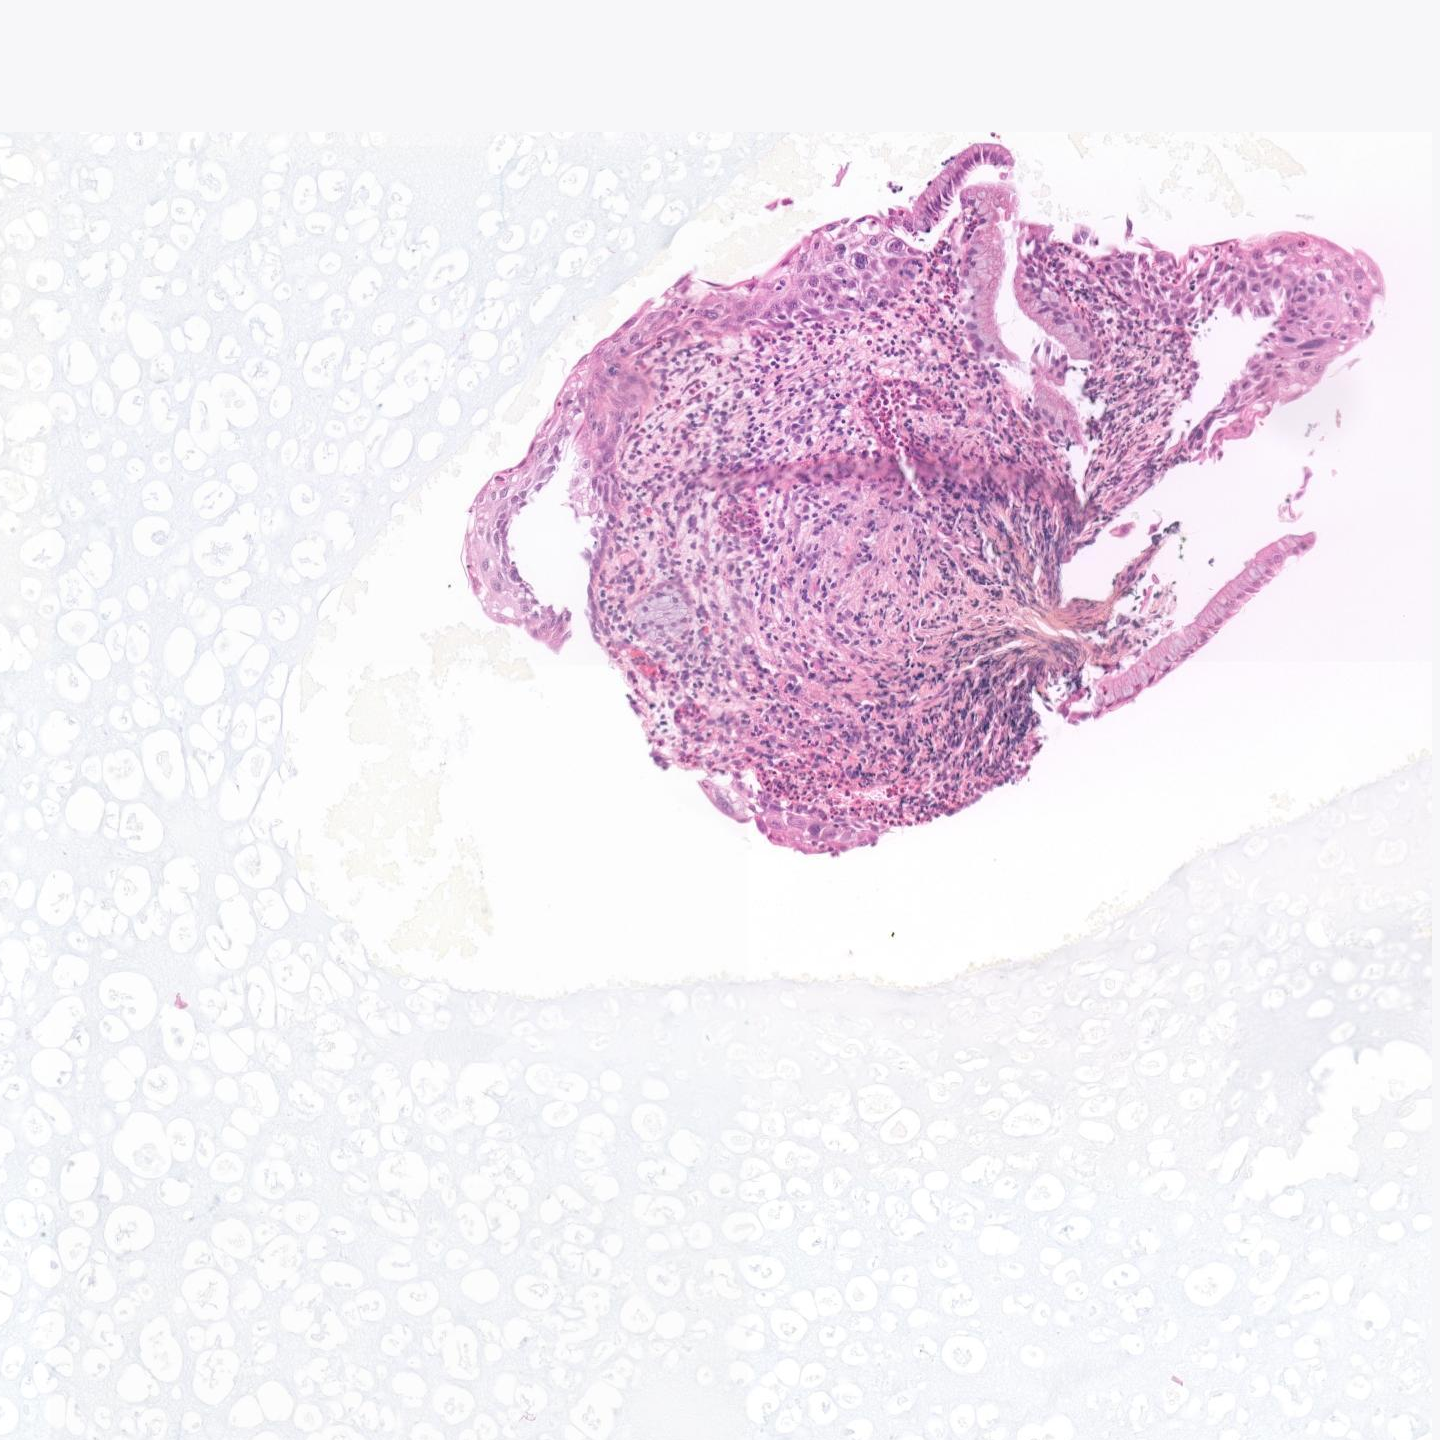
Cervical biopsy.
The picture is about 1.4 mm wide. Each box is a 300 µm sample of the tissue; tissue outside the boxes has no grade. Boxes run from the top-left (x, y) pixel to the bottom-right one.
Low-grade squamous intraepithelial lesion: (701, 165) to (1010, 474); (1114, 182) to (1424, 491); (362, 419) to (671, 729)